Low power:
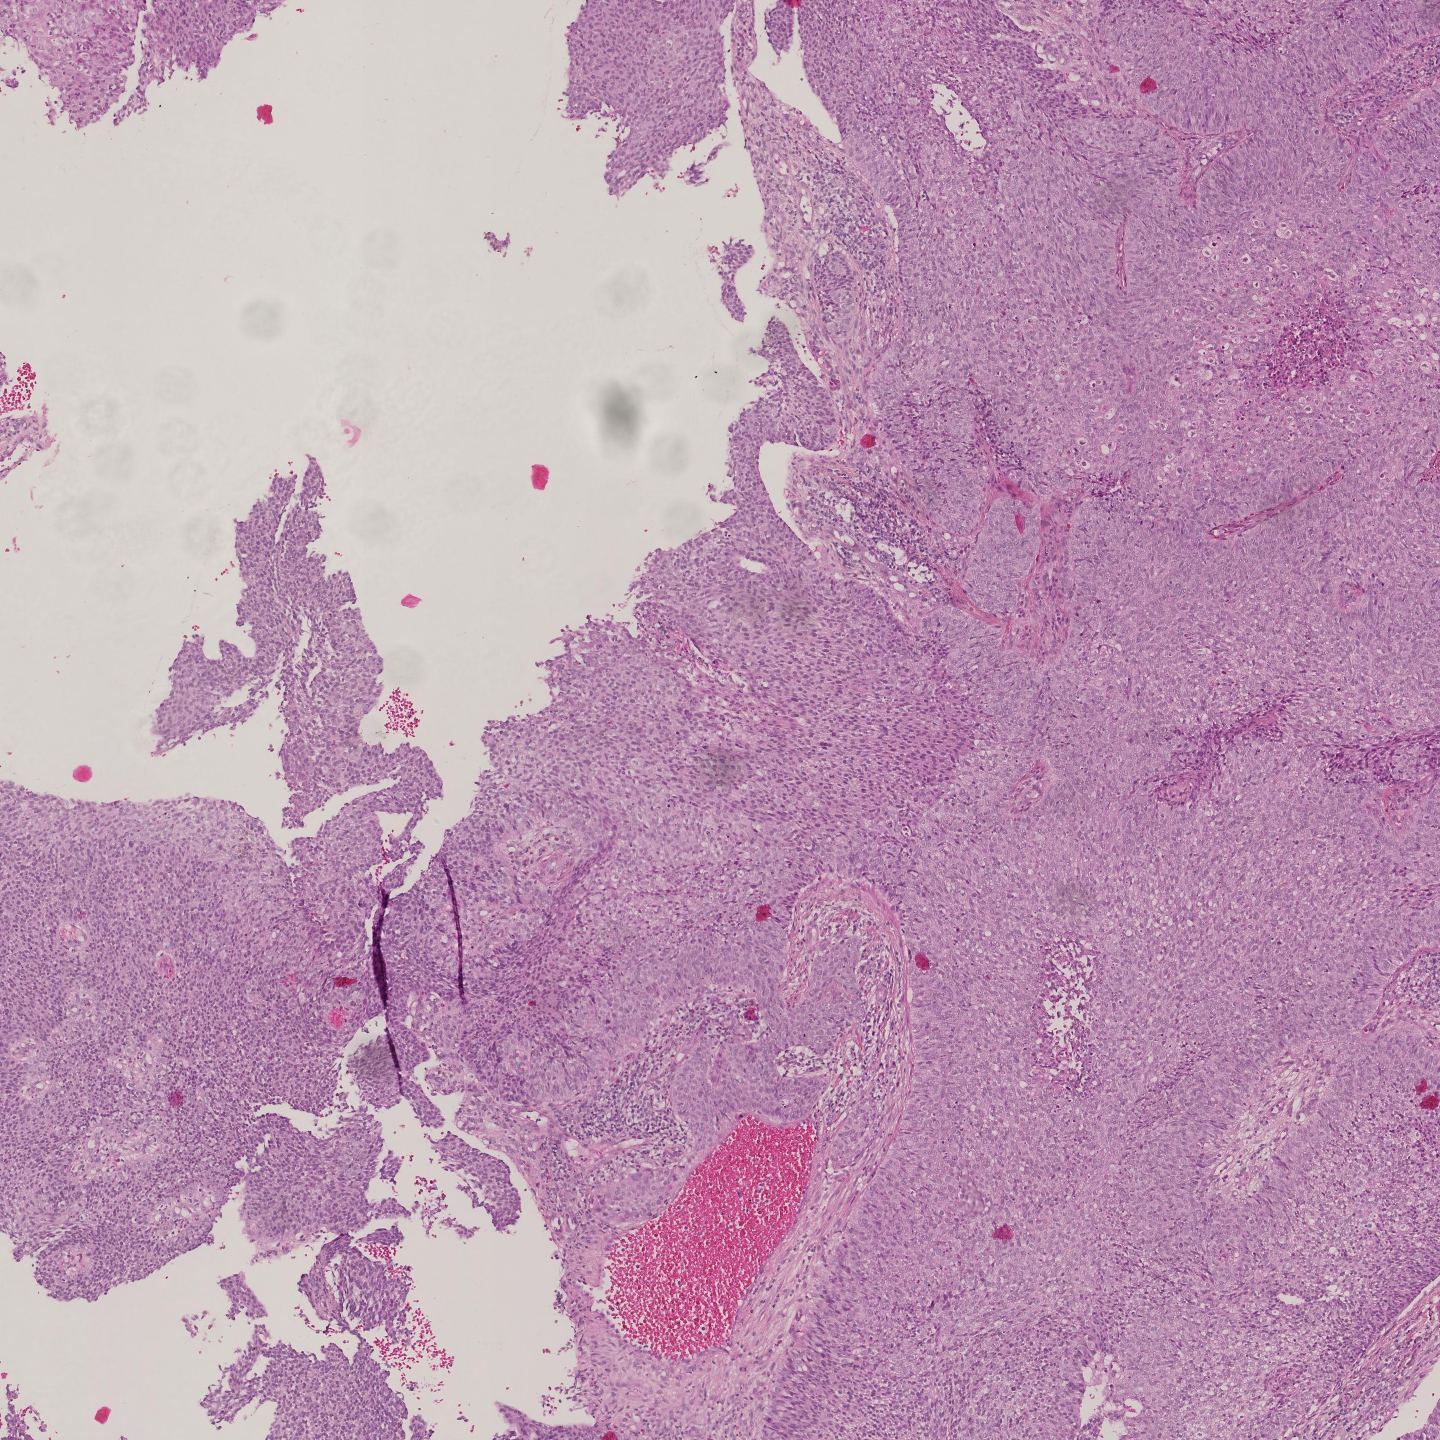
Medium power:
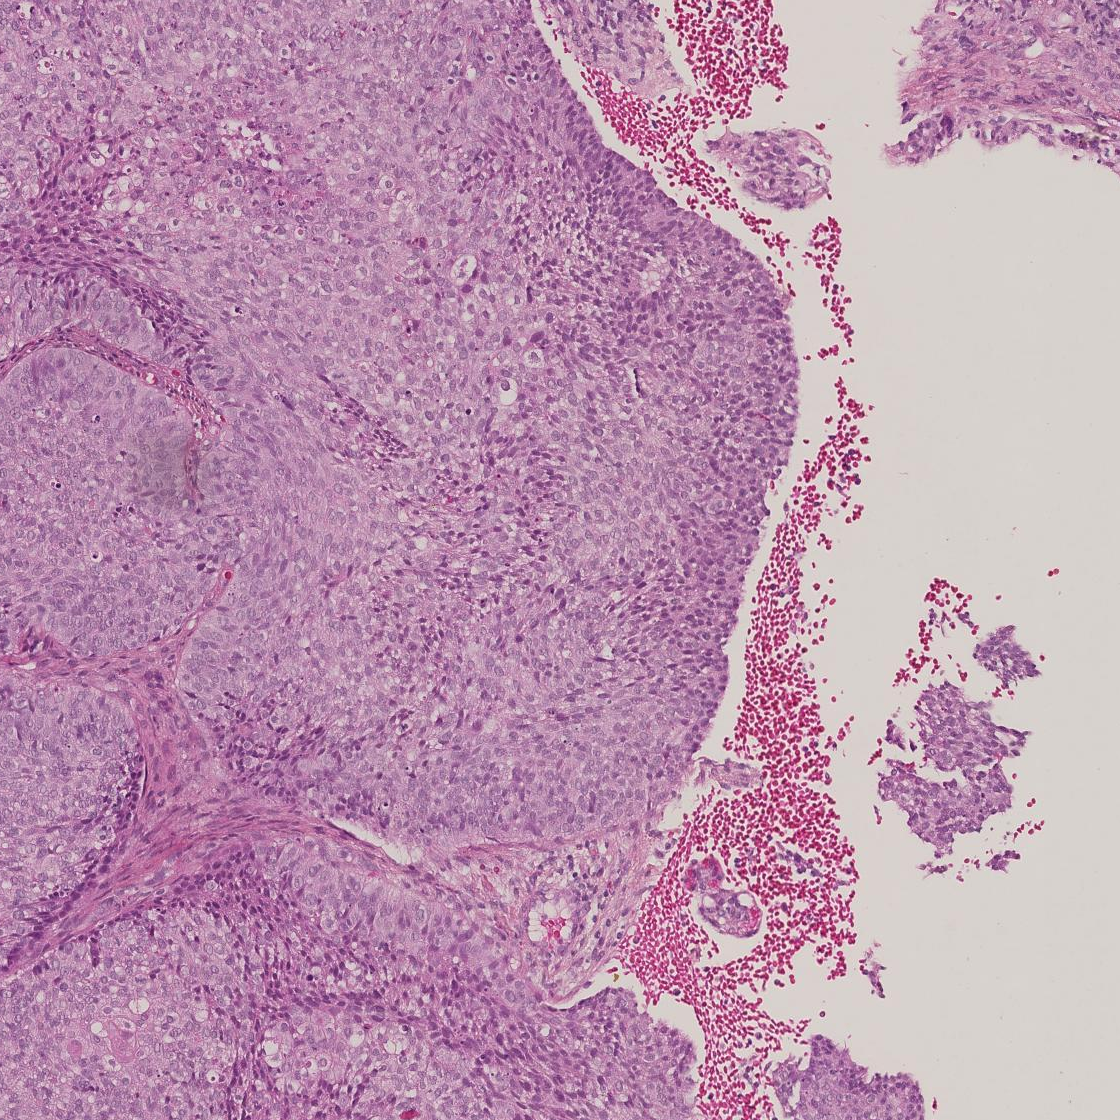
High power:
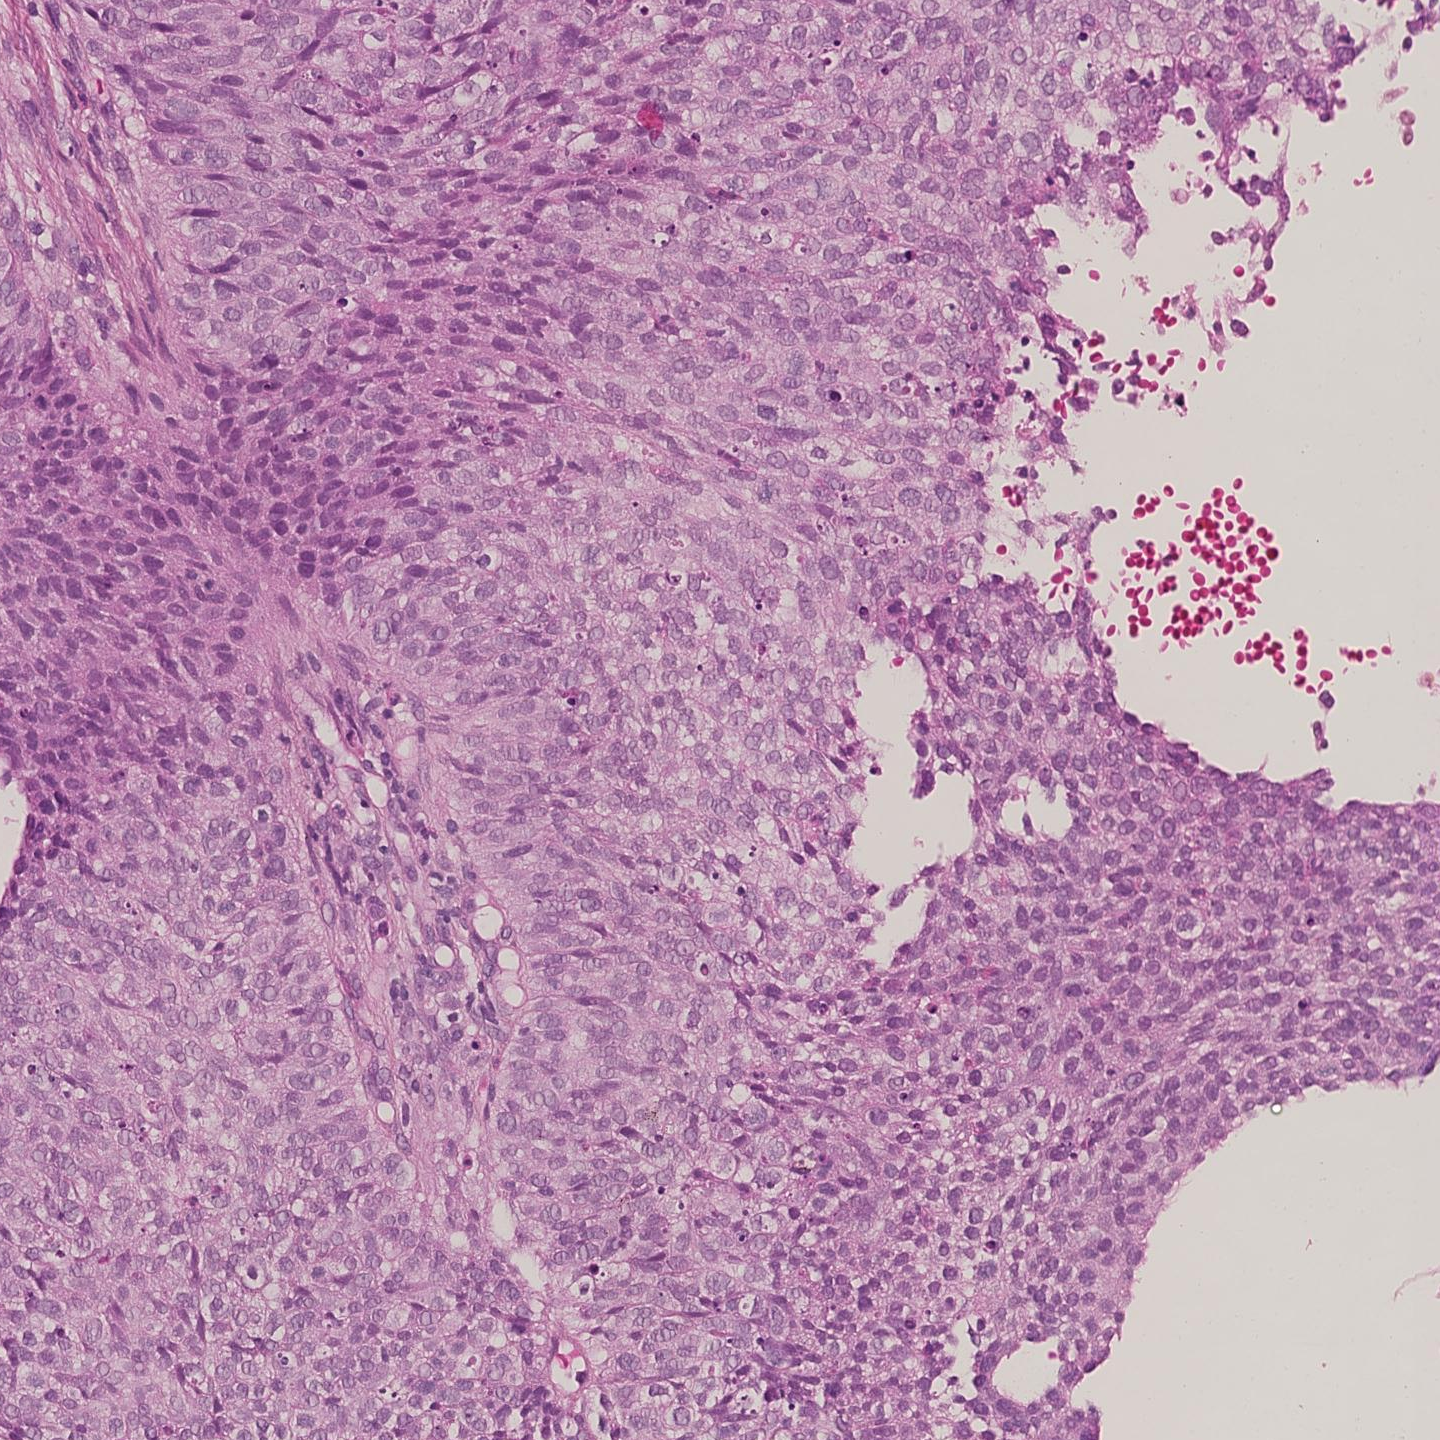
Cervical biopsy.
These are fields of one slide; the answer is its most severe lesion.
Most severe finding on the slide: invasive cancer (squamous carcinoma).